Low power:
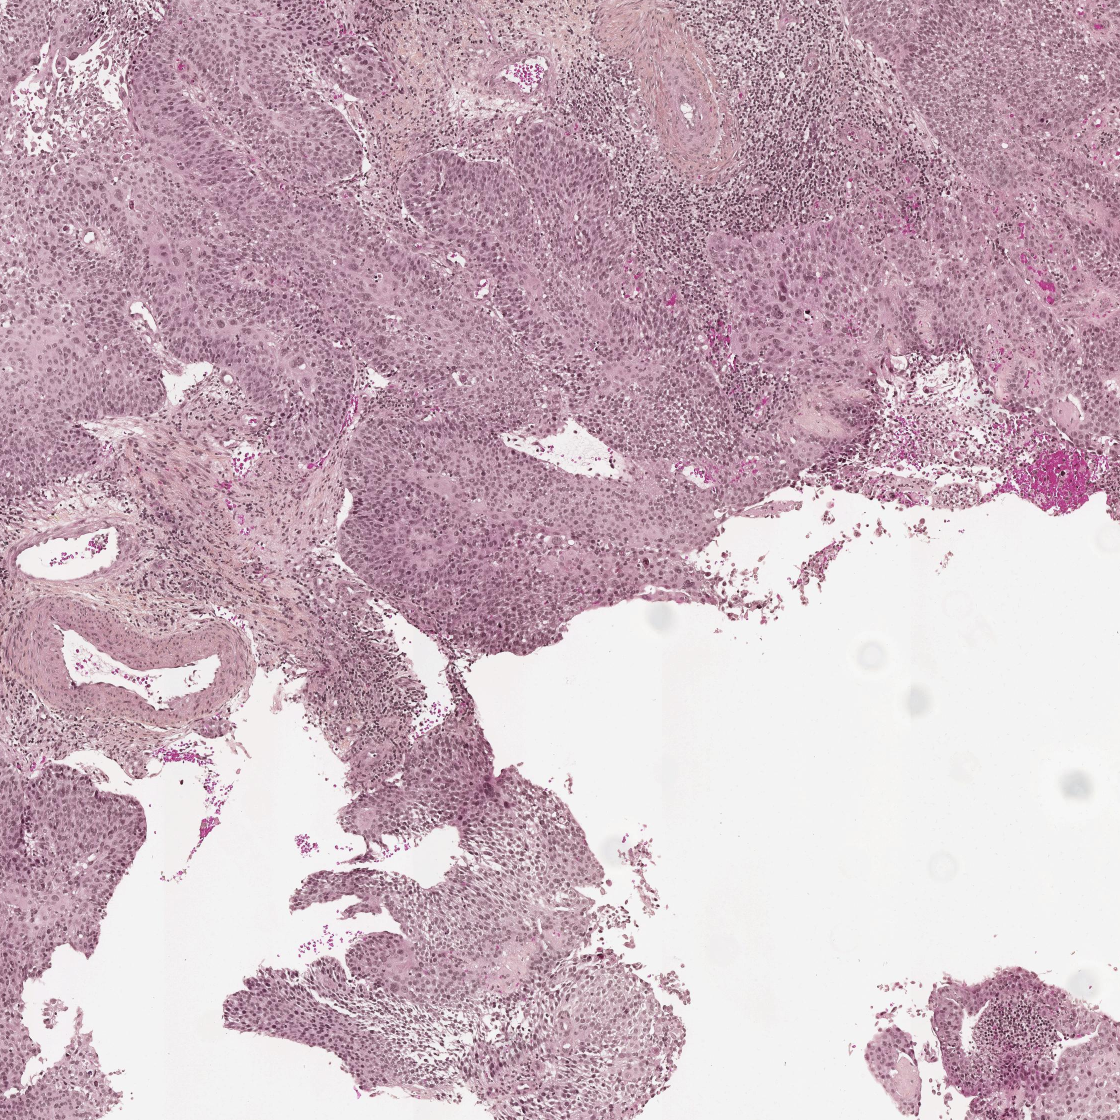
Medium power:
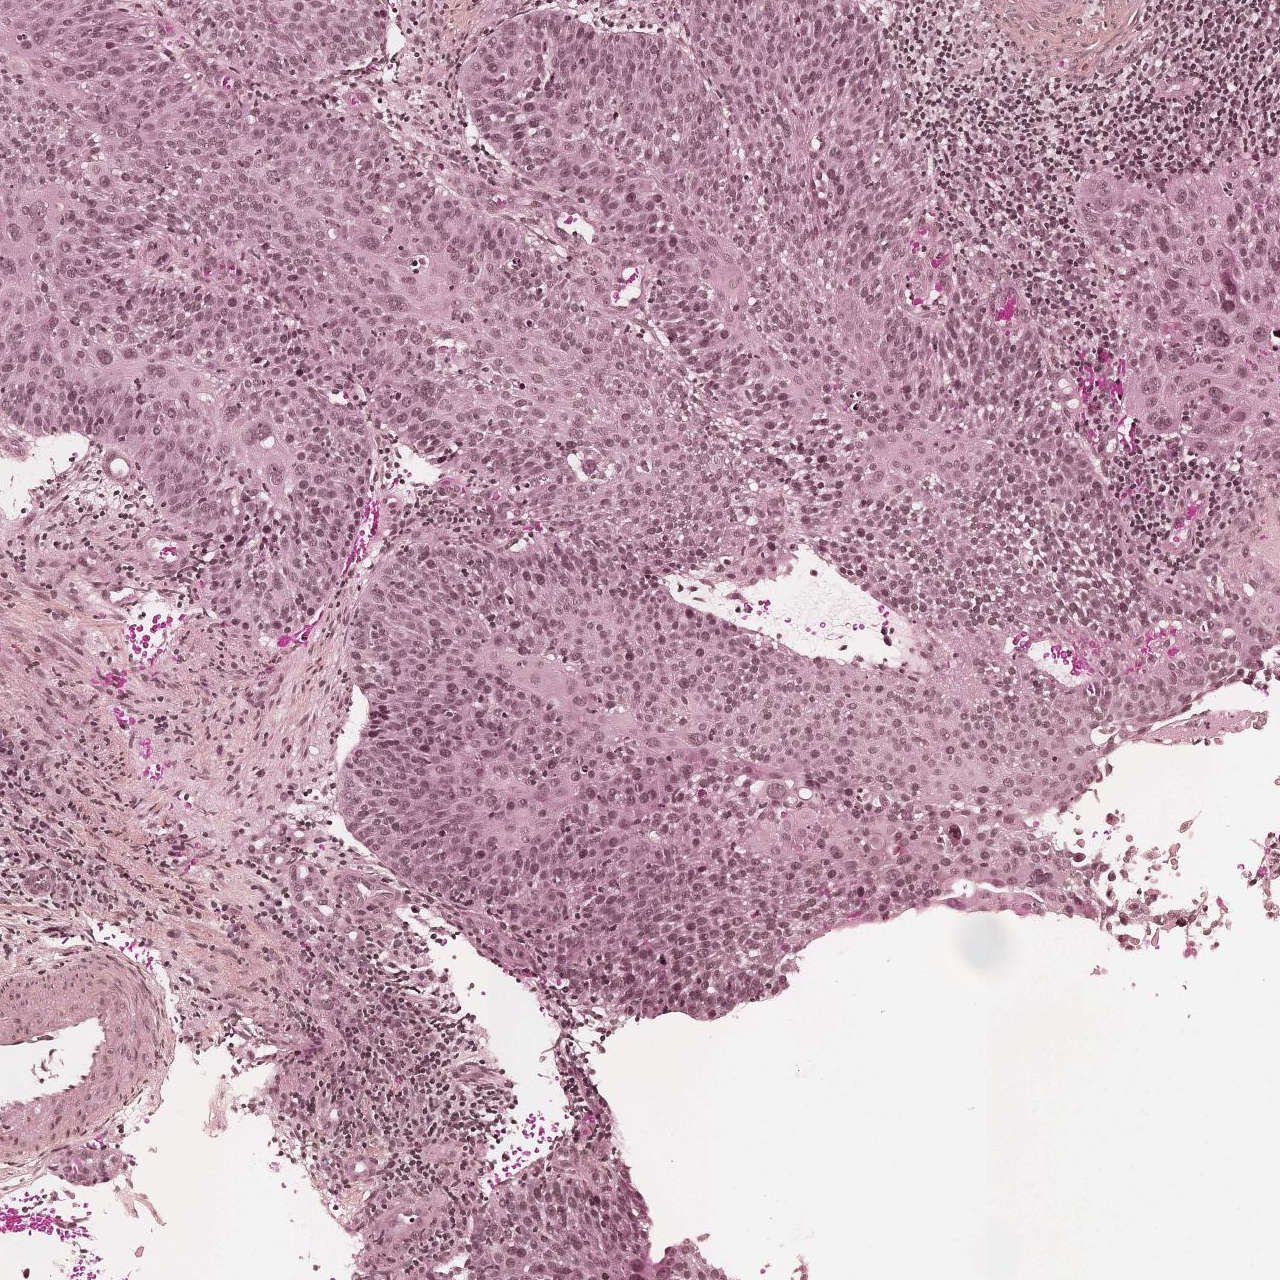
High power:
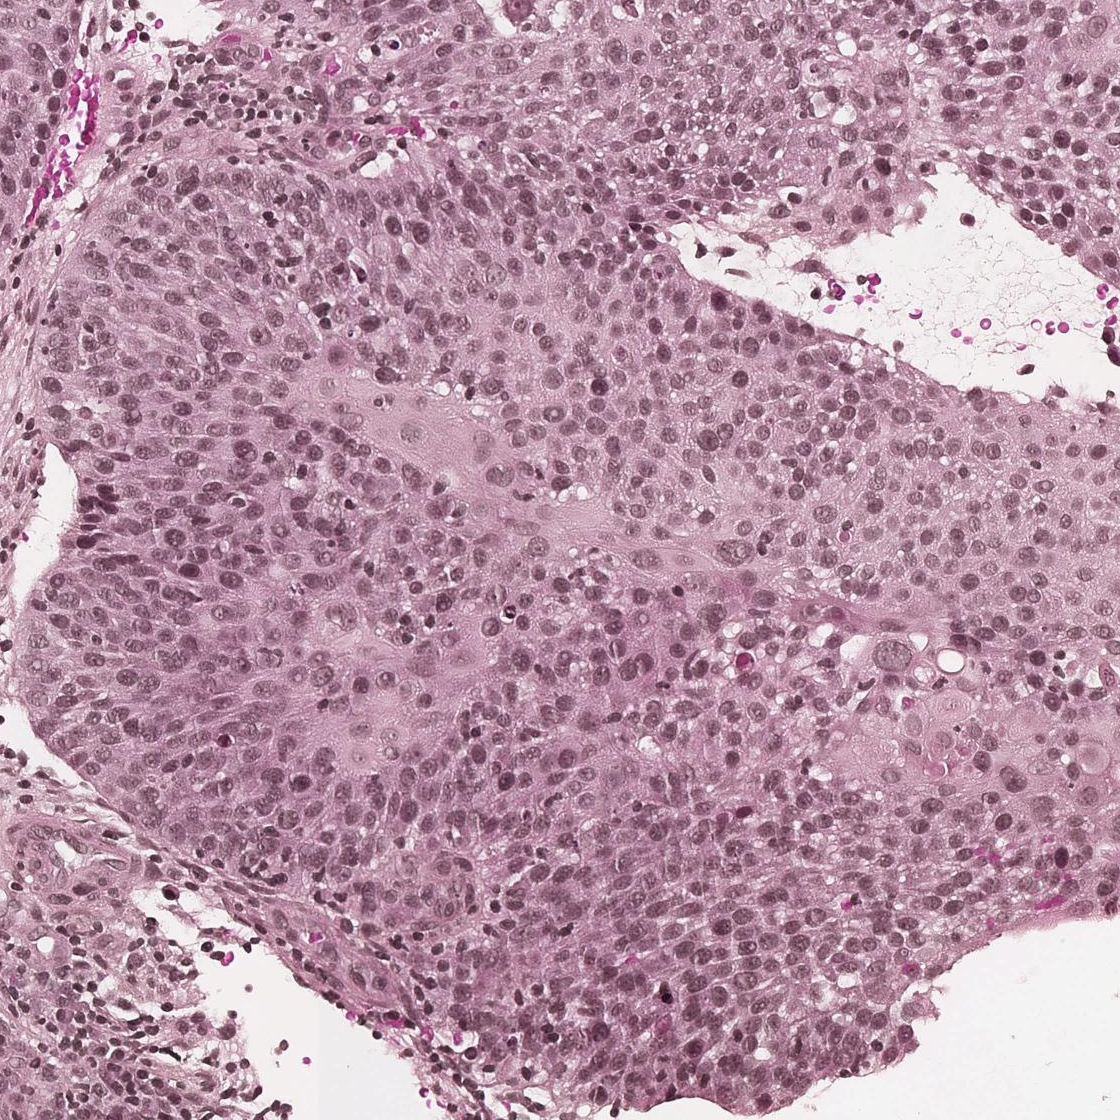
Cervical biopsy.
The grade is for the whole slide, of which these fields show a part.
Most severe finding on the slide: invasive cancer (squamous carcinoma).